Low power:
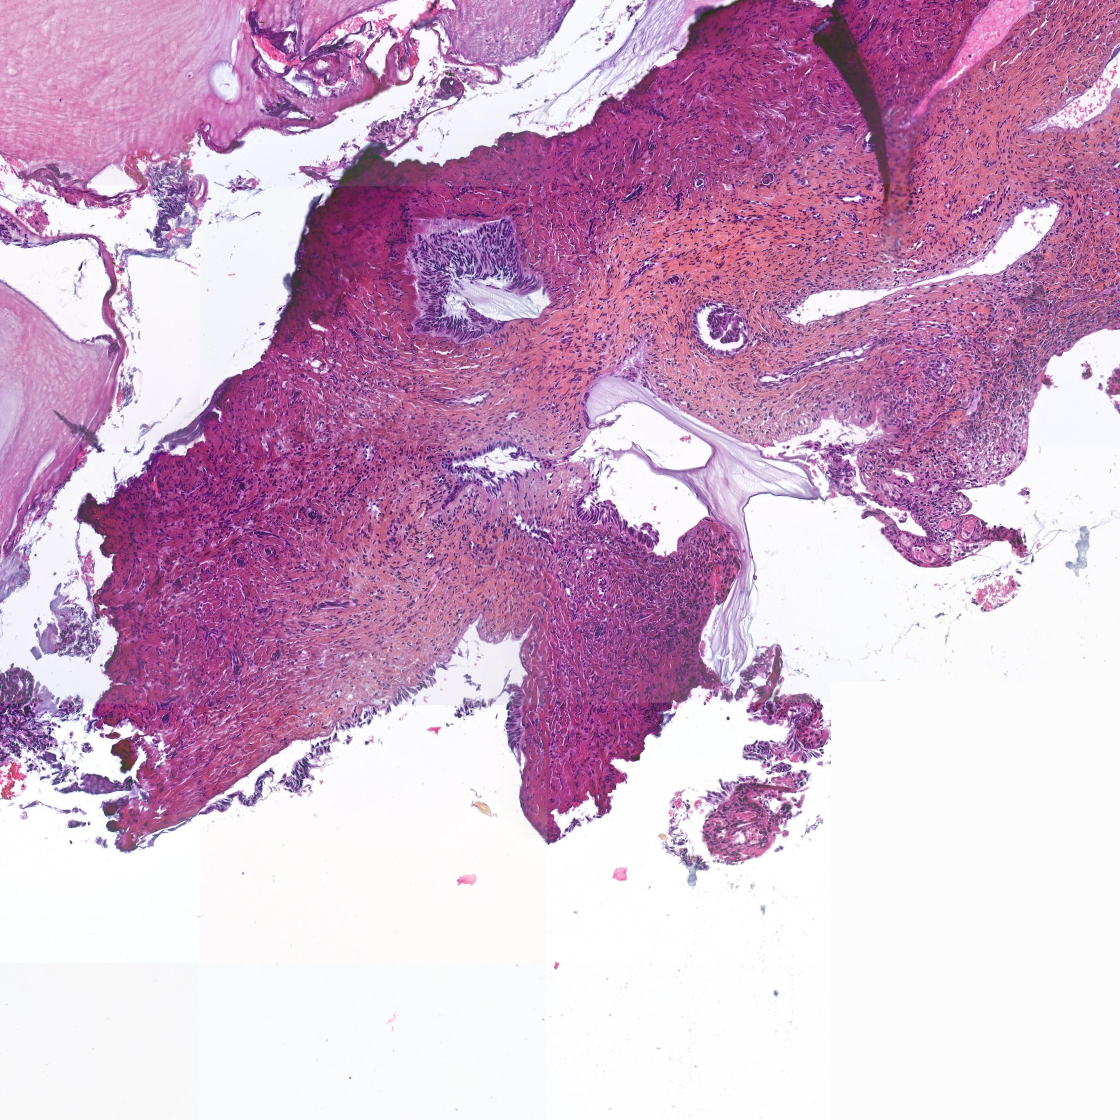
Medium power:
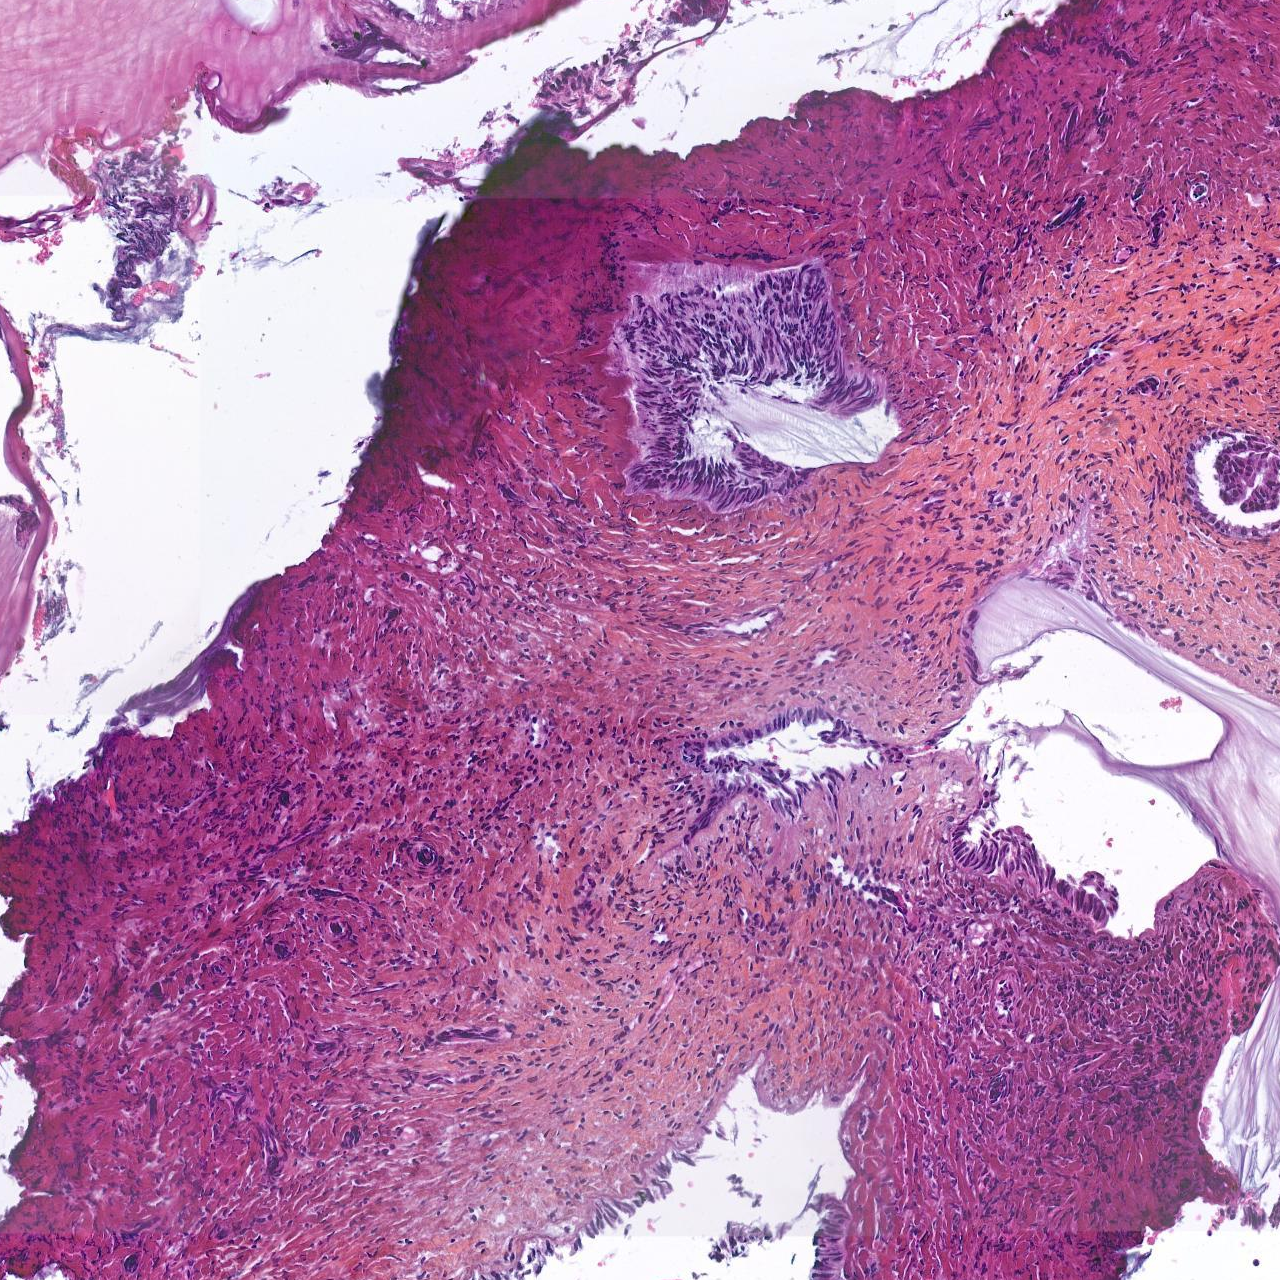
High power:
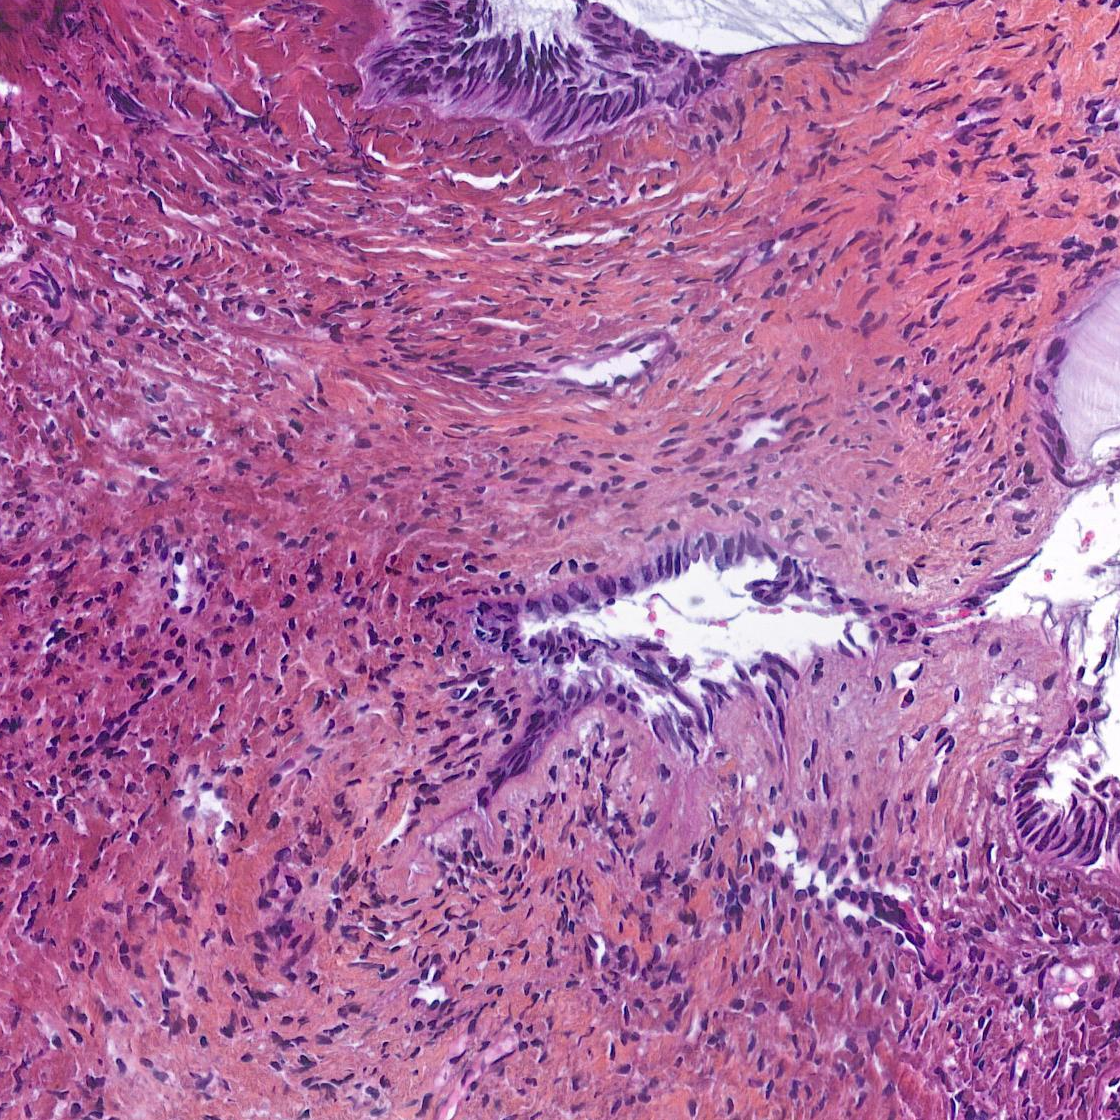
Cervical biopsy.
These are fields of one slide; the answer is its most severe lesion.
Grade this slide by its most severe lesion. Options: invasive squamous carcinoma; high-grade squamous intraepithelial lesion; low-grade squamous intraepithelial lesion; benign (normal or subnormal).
Benign (normal or subnormal).